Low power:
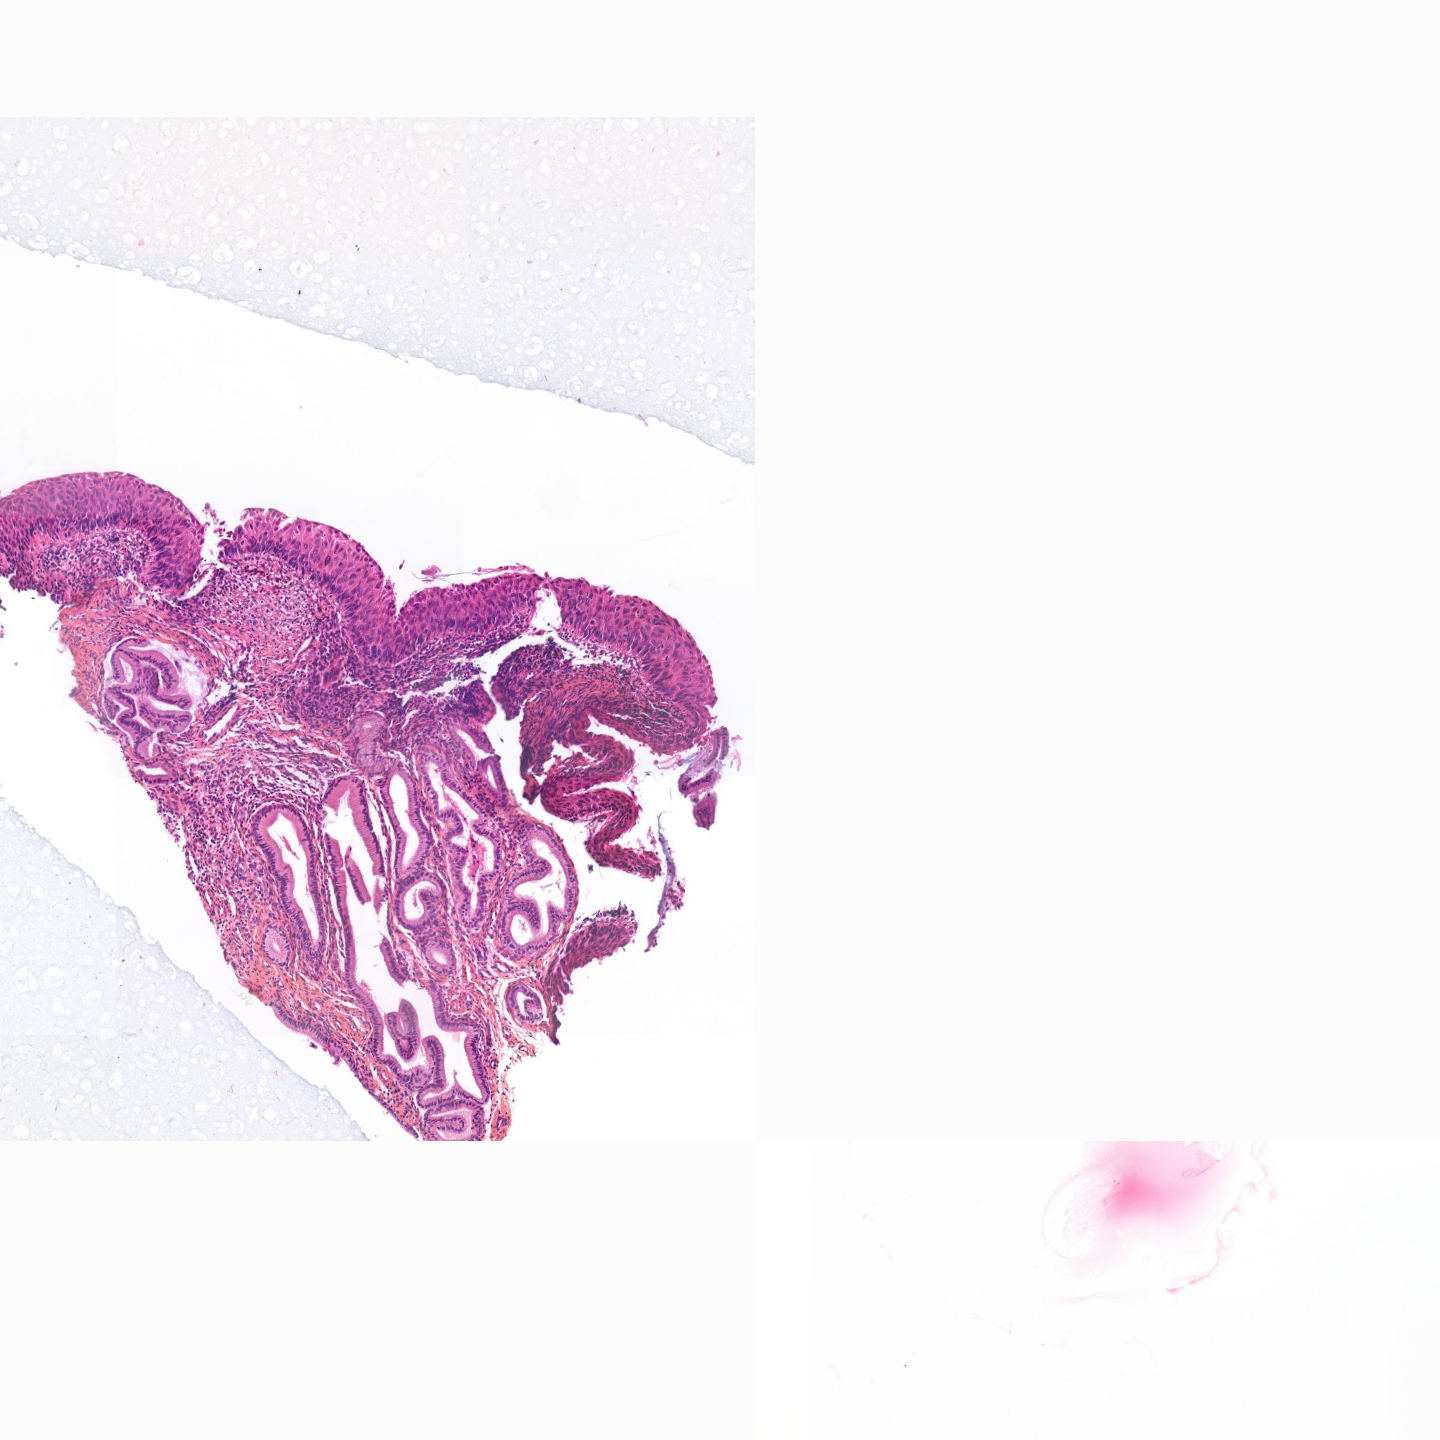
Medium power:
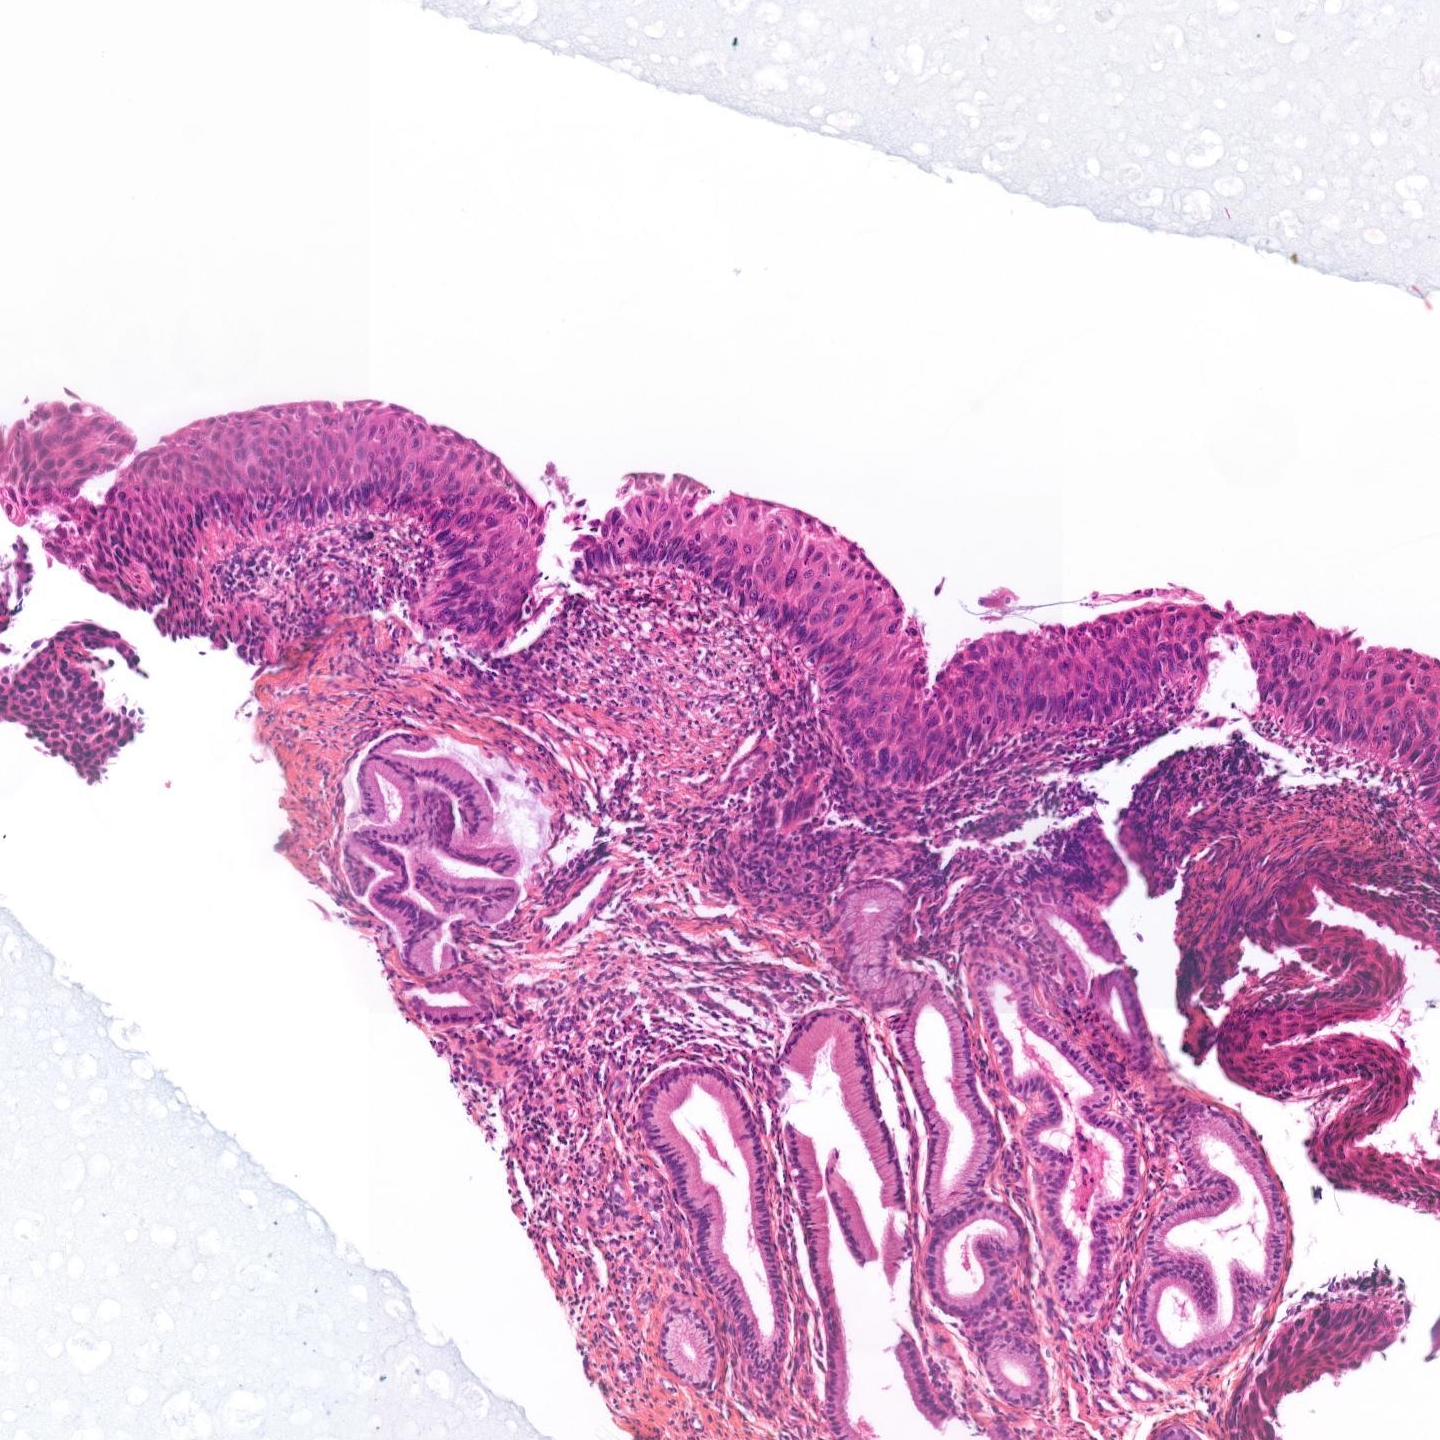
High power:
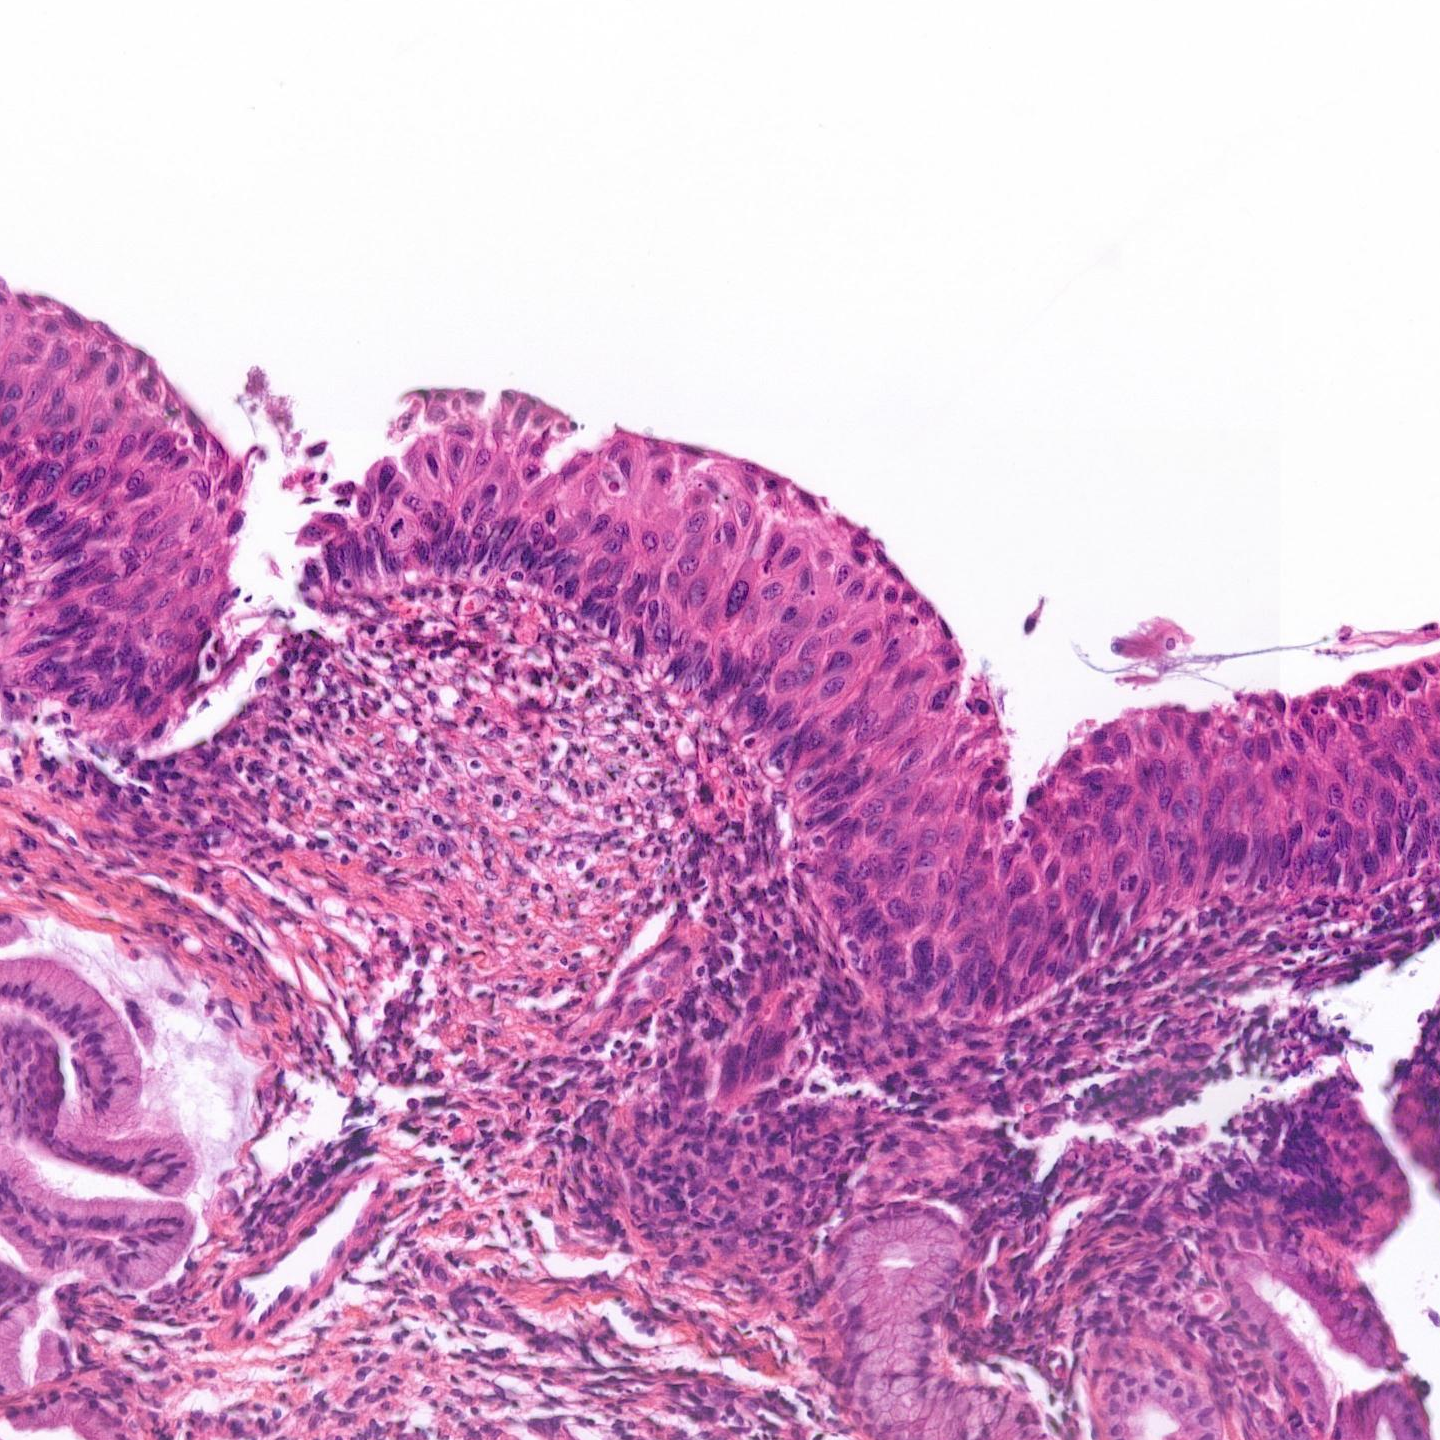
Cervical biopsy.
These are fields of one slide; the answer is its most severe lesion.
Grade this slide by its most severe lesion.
Most severe finding on the slide: HSIL (high-grade squamous intraepithelial lesion).